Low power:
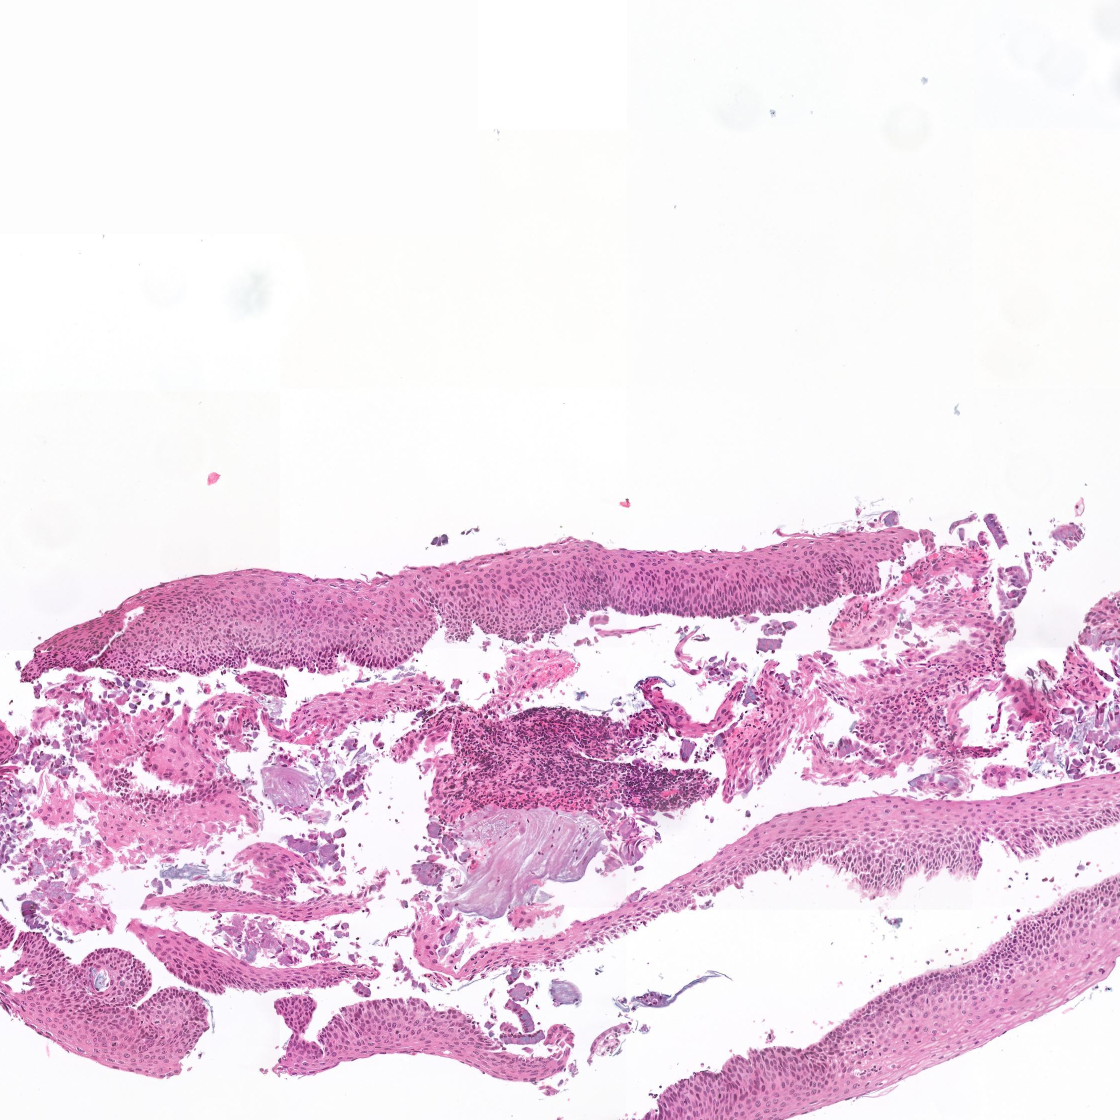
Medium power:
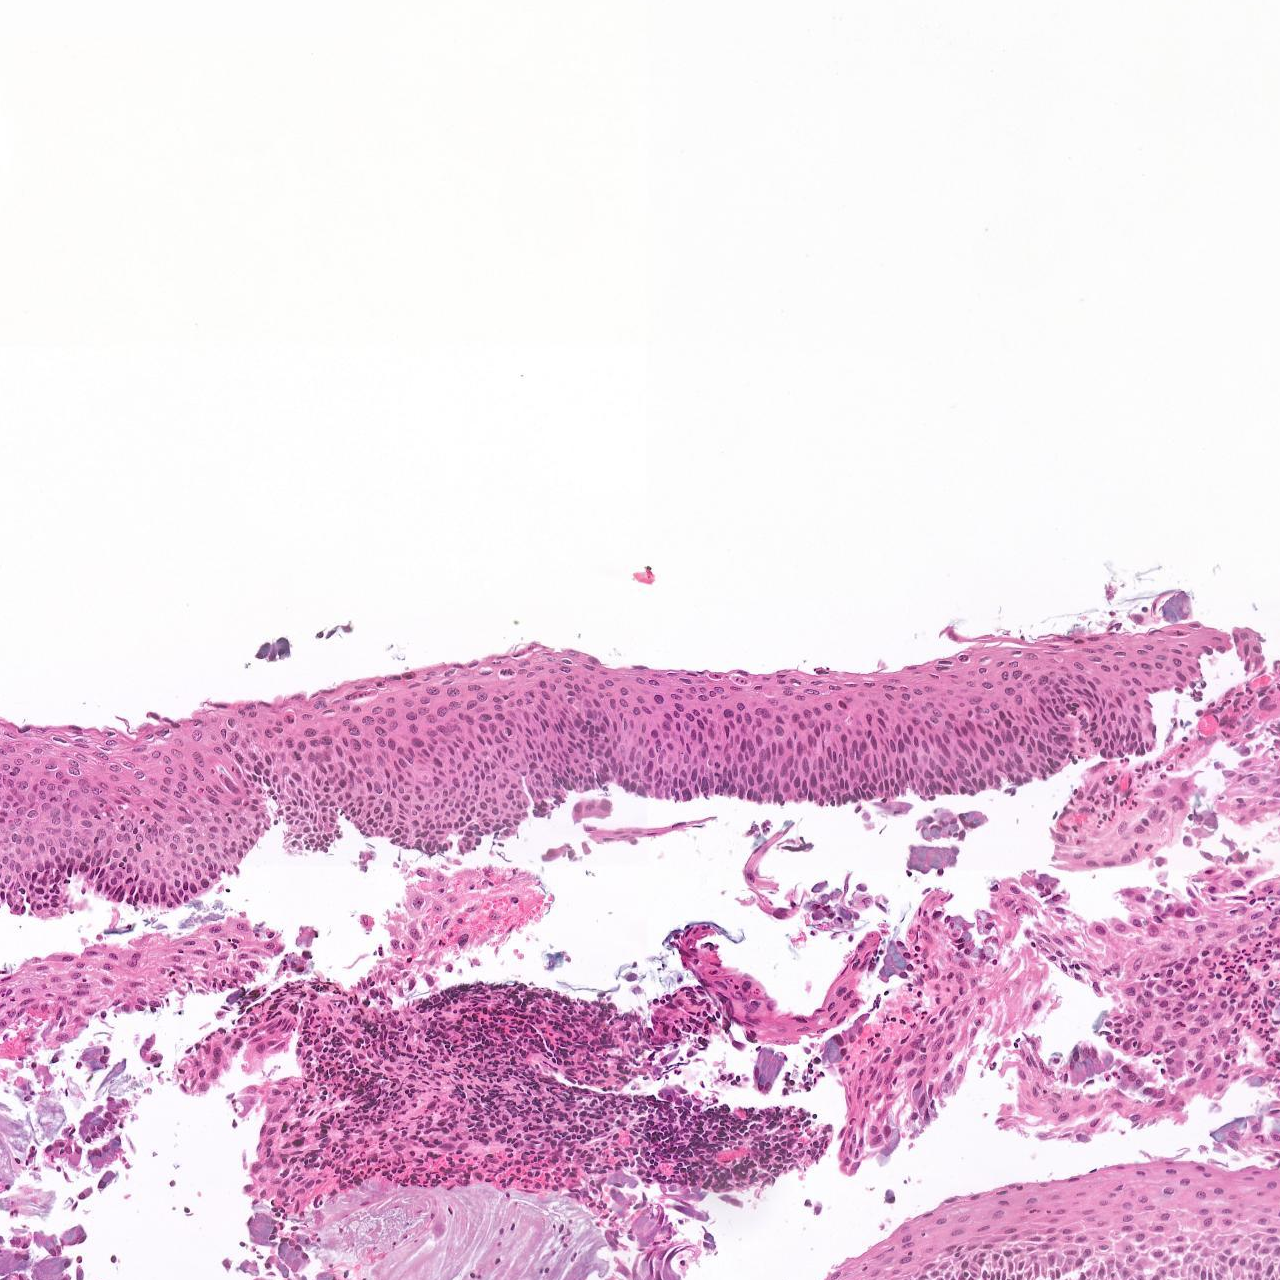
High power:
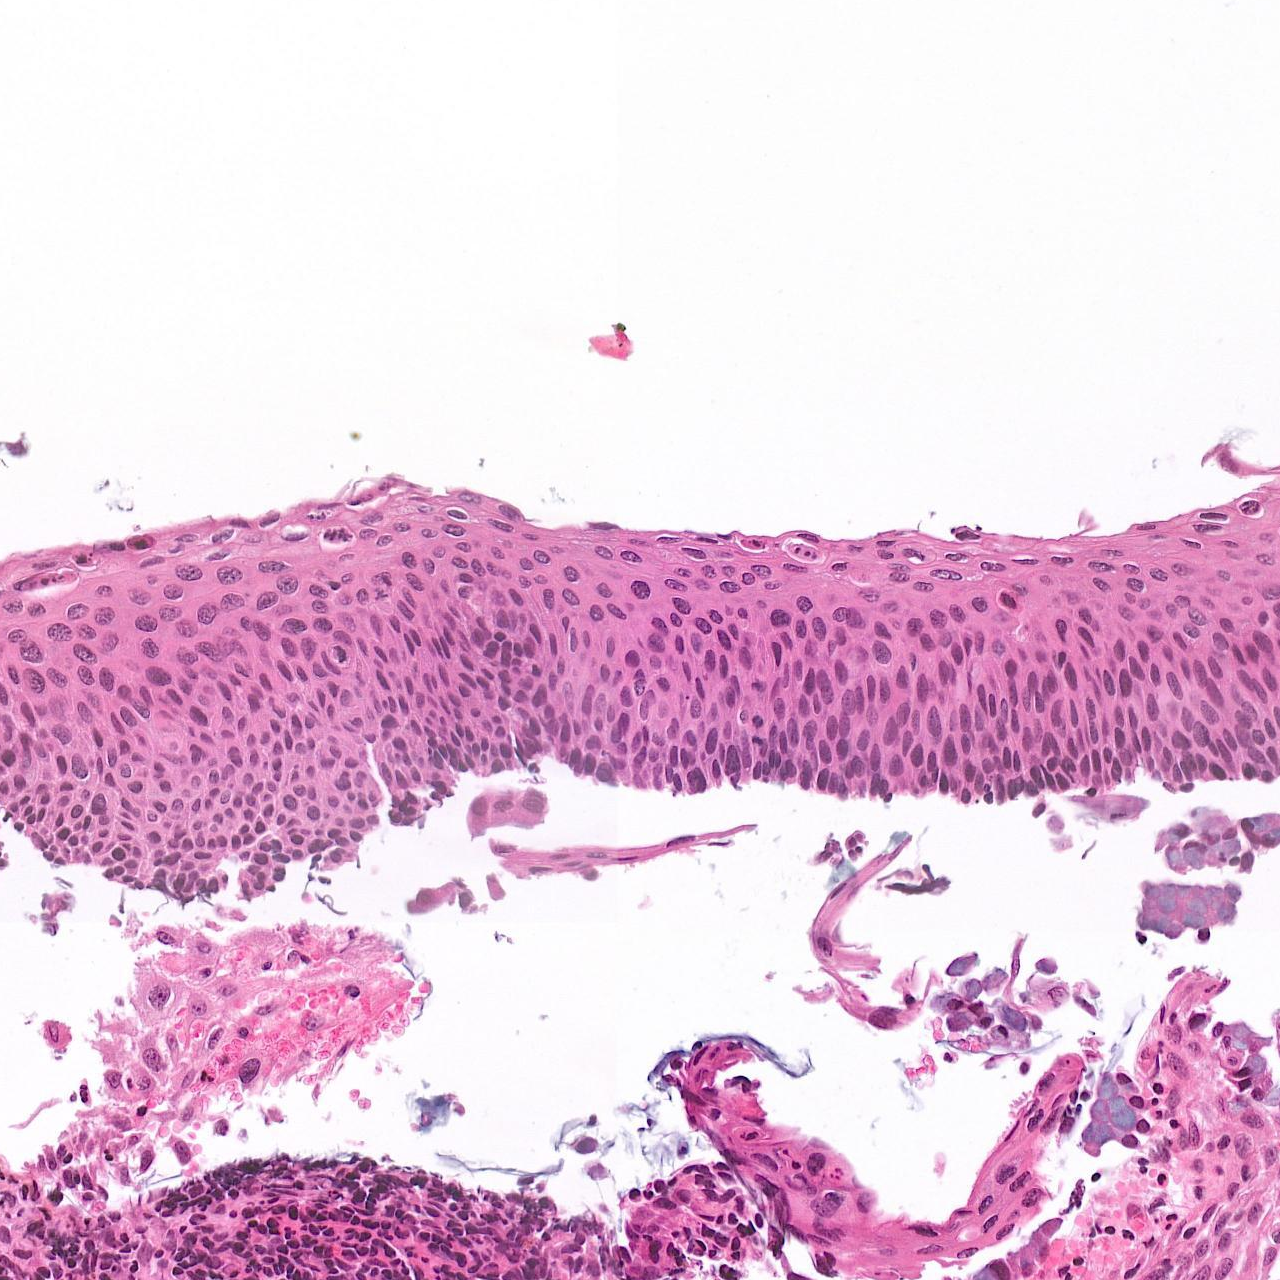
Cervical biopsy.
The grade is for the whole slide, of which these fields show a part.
Most severe finding on the slide: high-grade squamous intraepithelial lesion.